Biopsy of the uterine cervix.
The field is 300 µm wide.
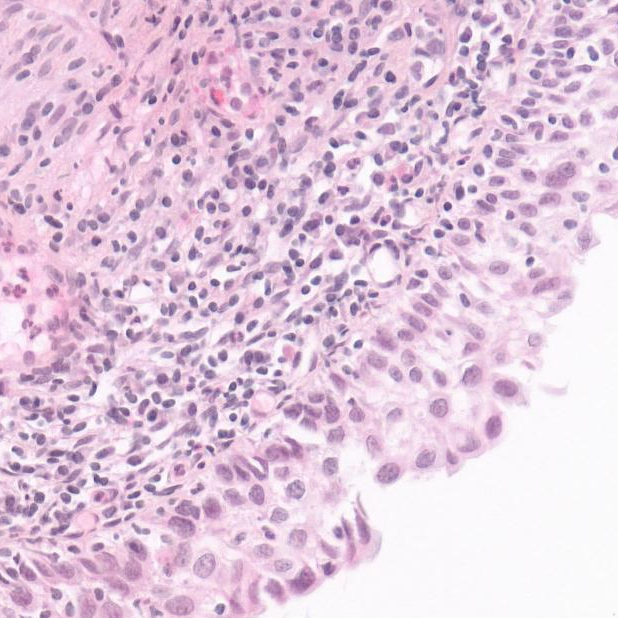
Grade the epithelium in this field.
High-grade squamous intraepithelial lesion.